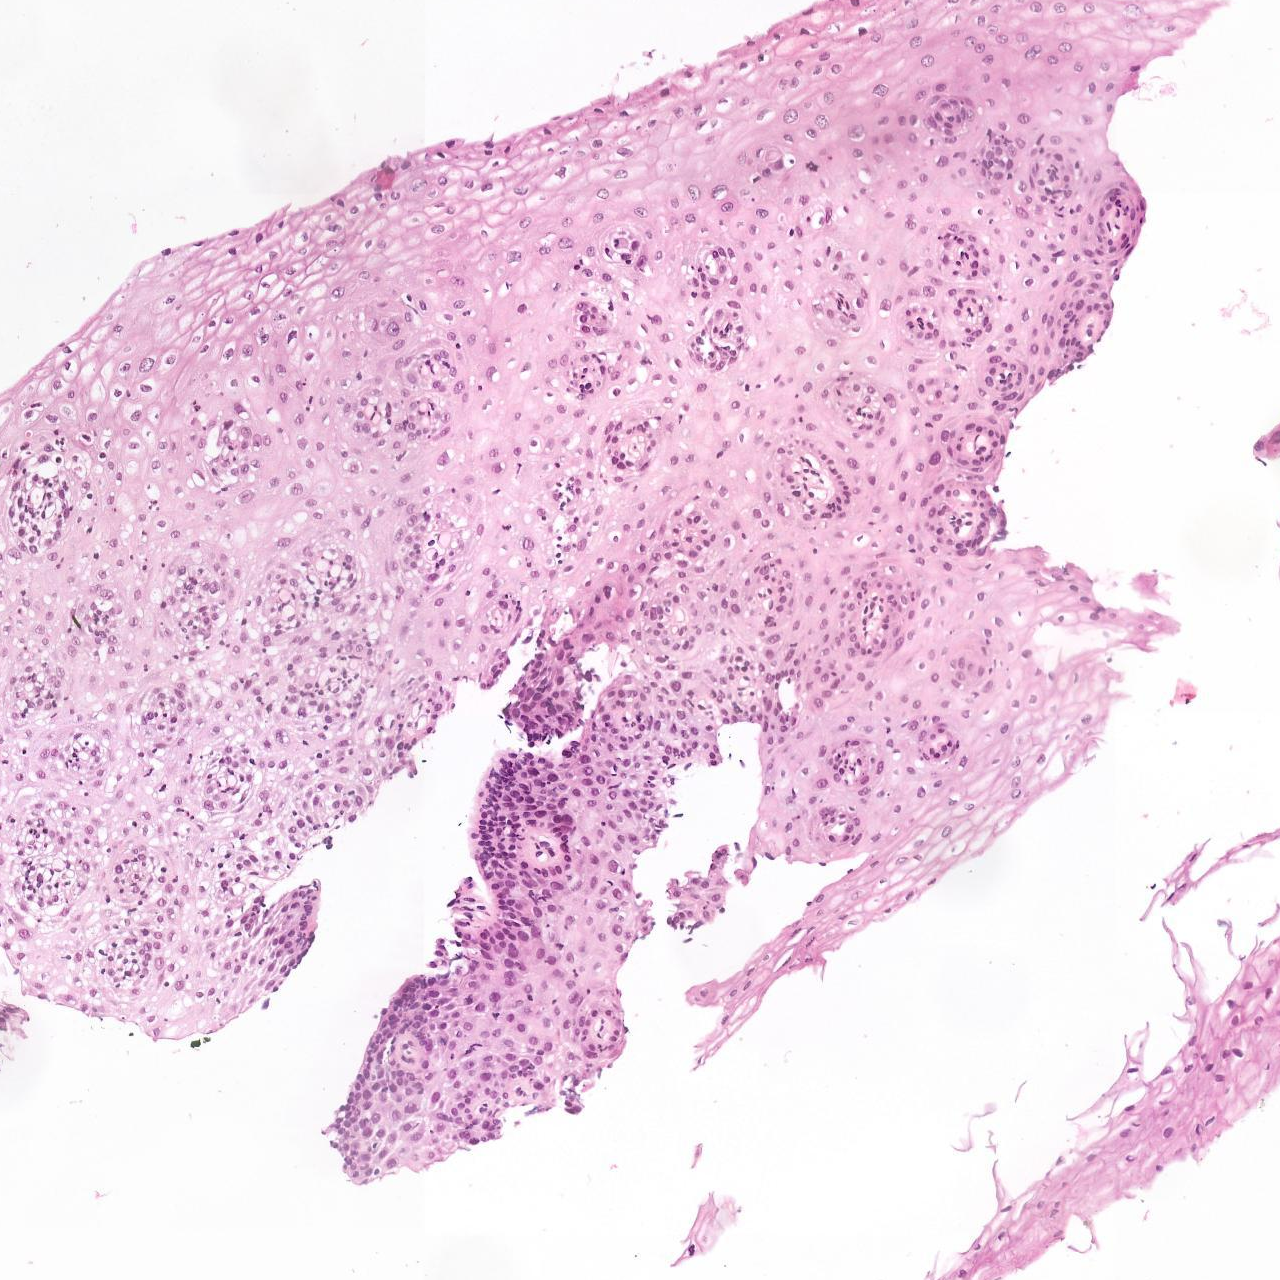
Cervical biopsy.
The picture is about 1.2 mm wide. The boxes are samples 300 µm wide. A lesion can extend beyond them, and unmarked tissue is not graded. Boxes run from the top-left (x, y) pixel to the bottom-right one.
Benign (normal or subnormal): (809, 116) to (1118, 425); (176, 384) to (485, 693); (774, 552) to (1083, 861); (388, 923) to (697, 1233)